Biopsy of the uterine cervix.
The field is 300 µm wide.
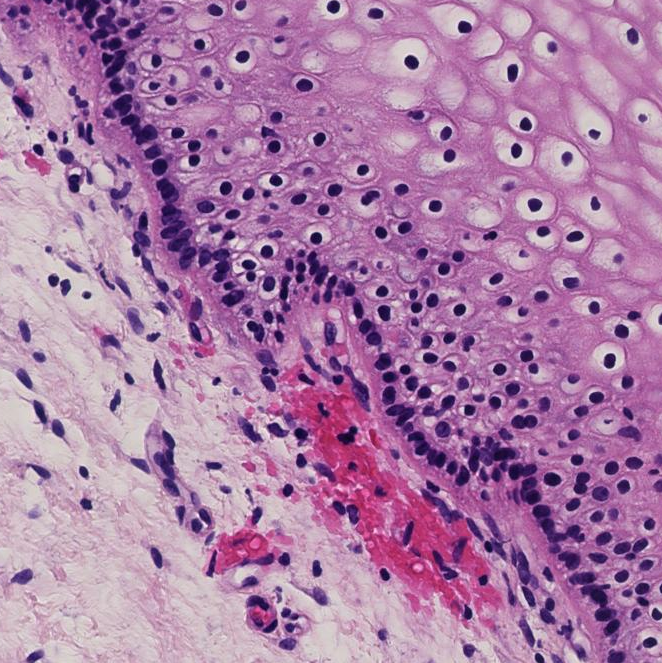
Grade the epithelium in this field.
Benign (normal or subnormal).